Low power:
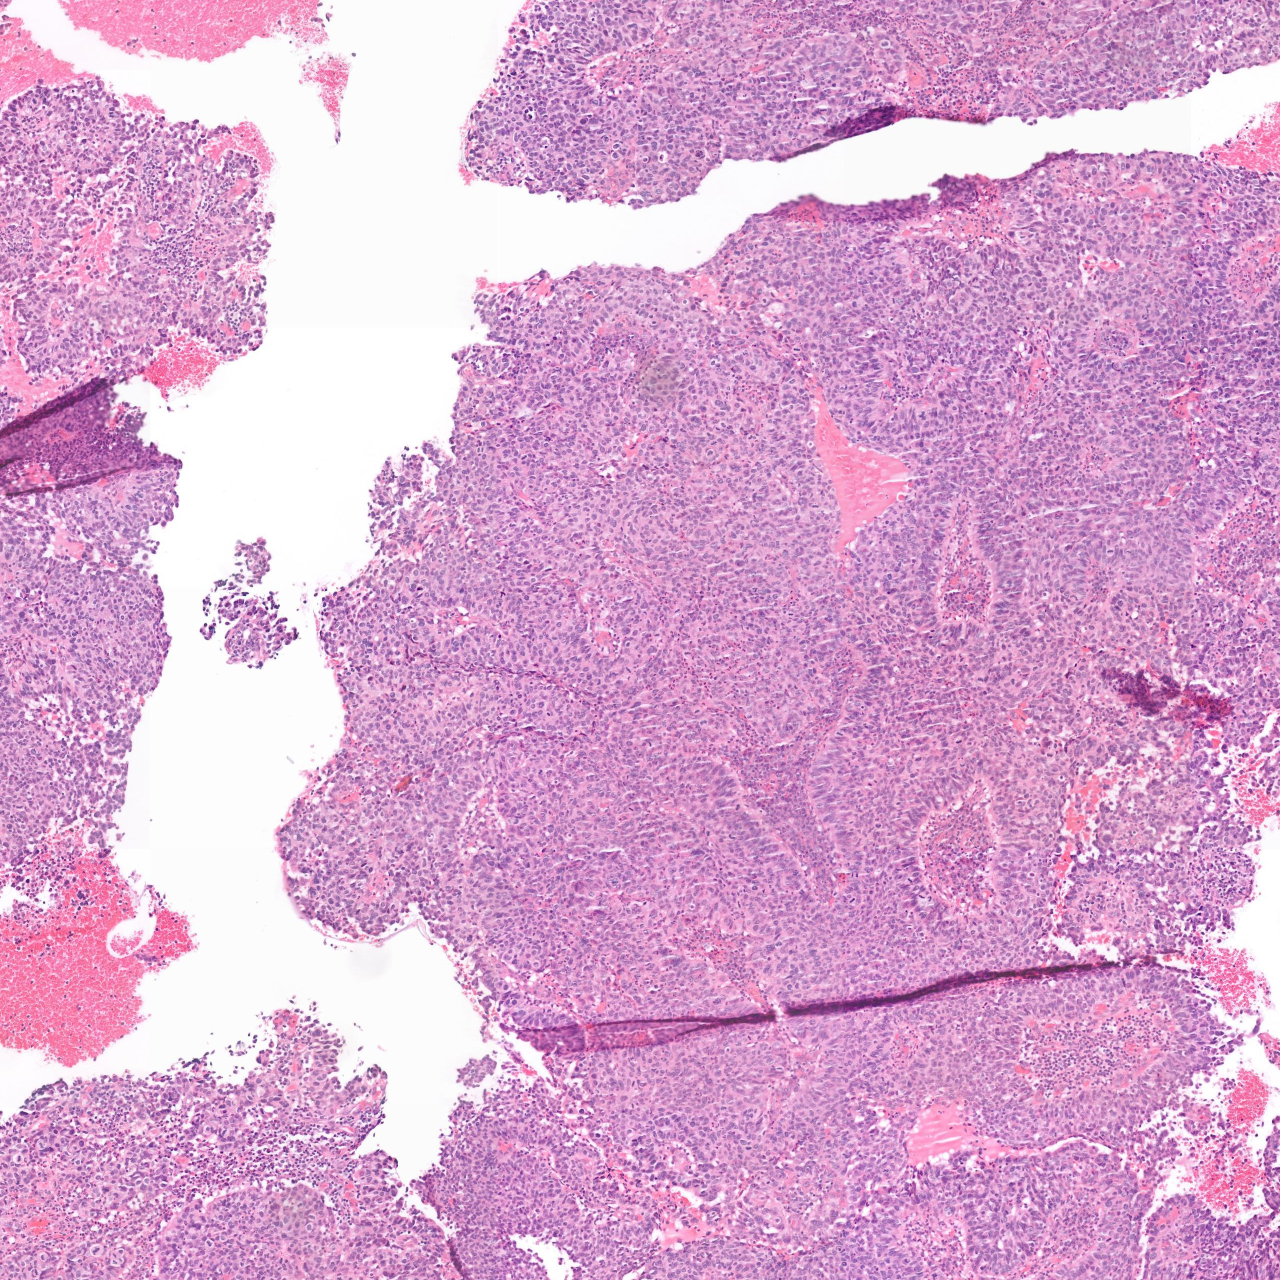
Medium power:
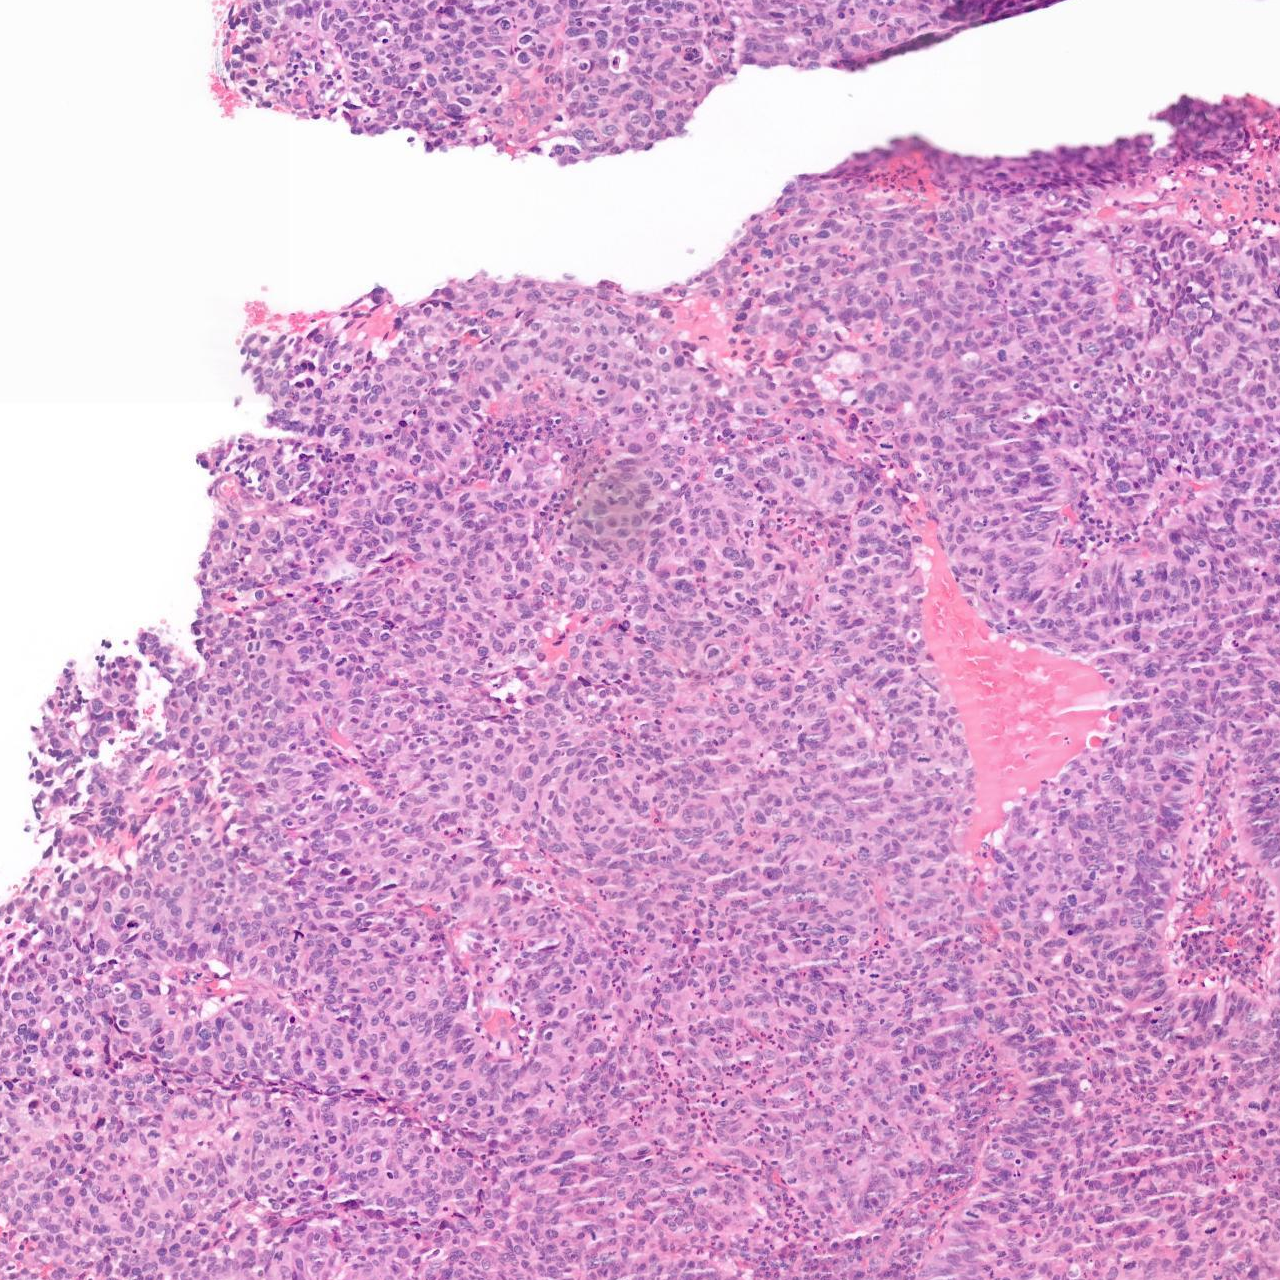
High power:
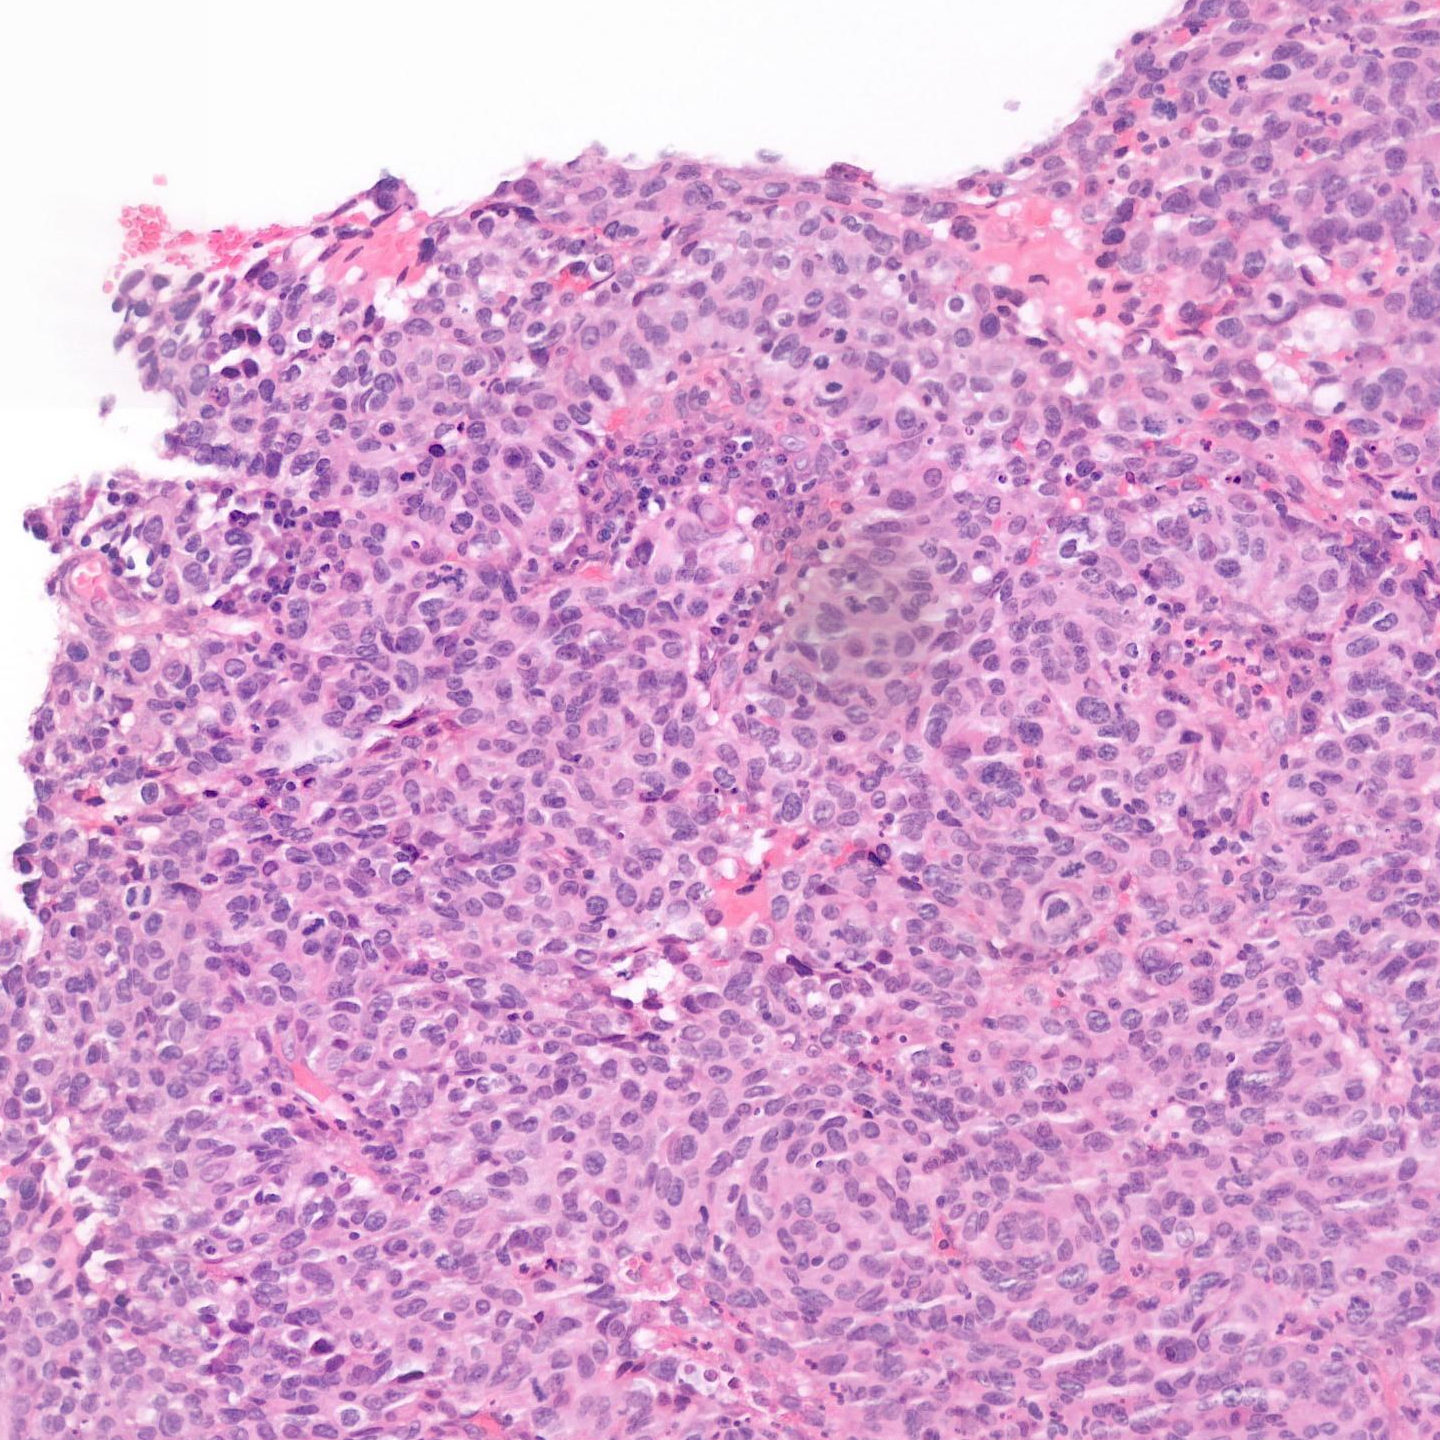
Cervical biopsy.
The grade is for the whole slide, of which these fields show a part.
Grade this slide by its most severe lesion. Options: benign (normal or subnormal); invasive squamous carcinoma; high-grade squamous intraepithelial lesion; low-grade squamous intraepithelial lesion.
Invasive squamous carcinoma.